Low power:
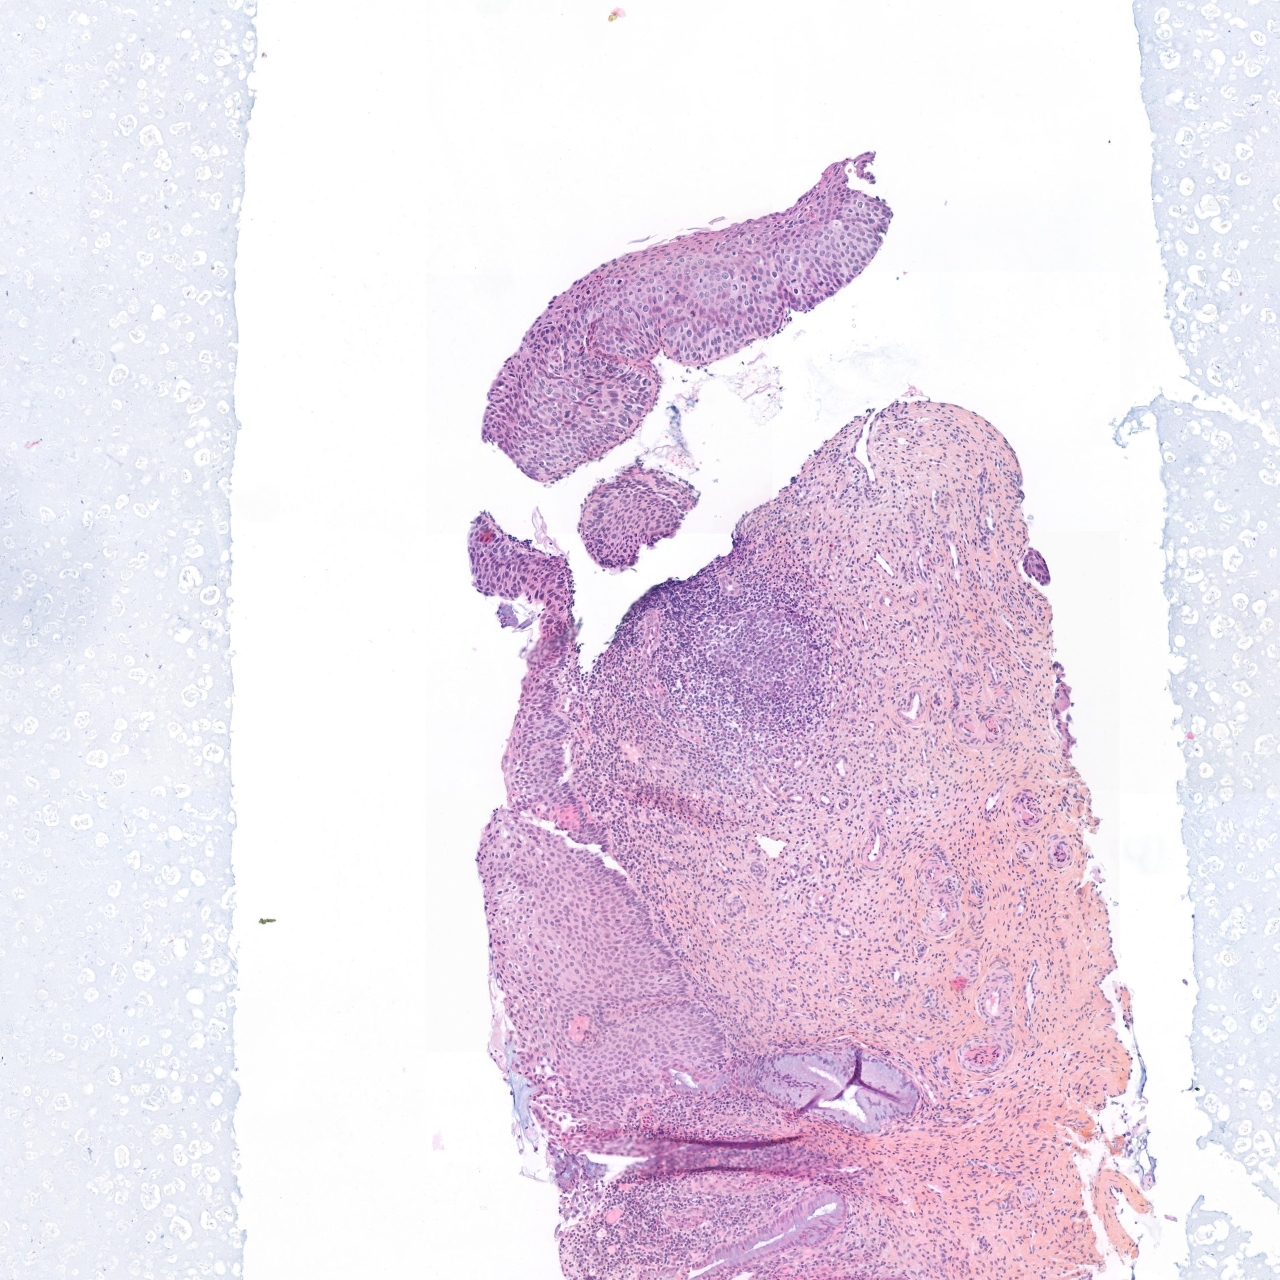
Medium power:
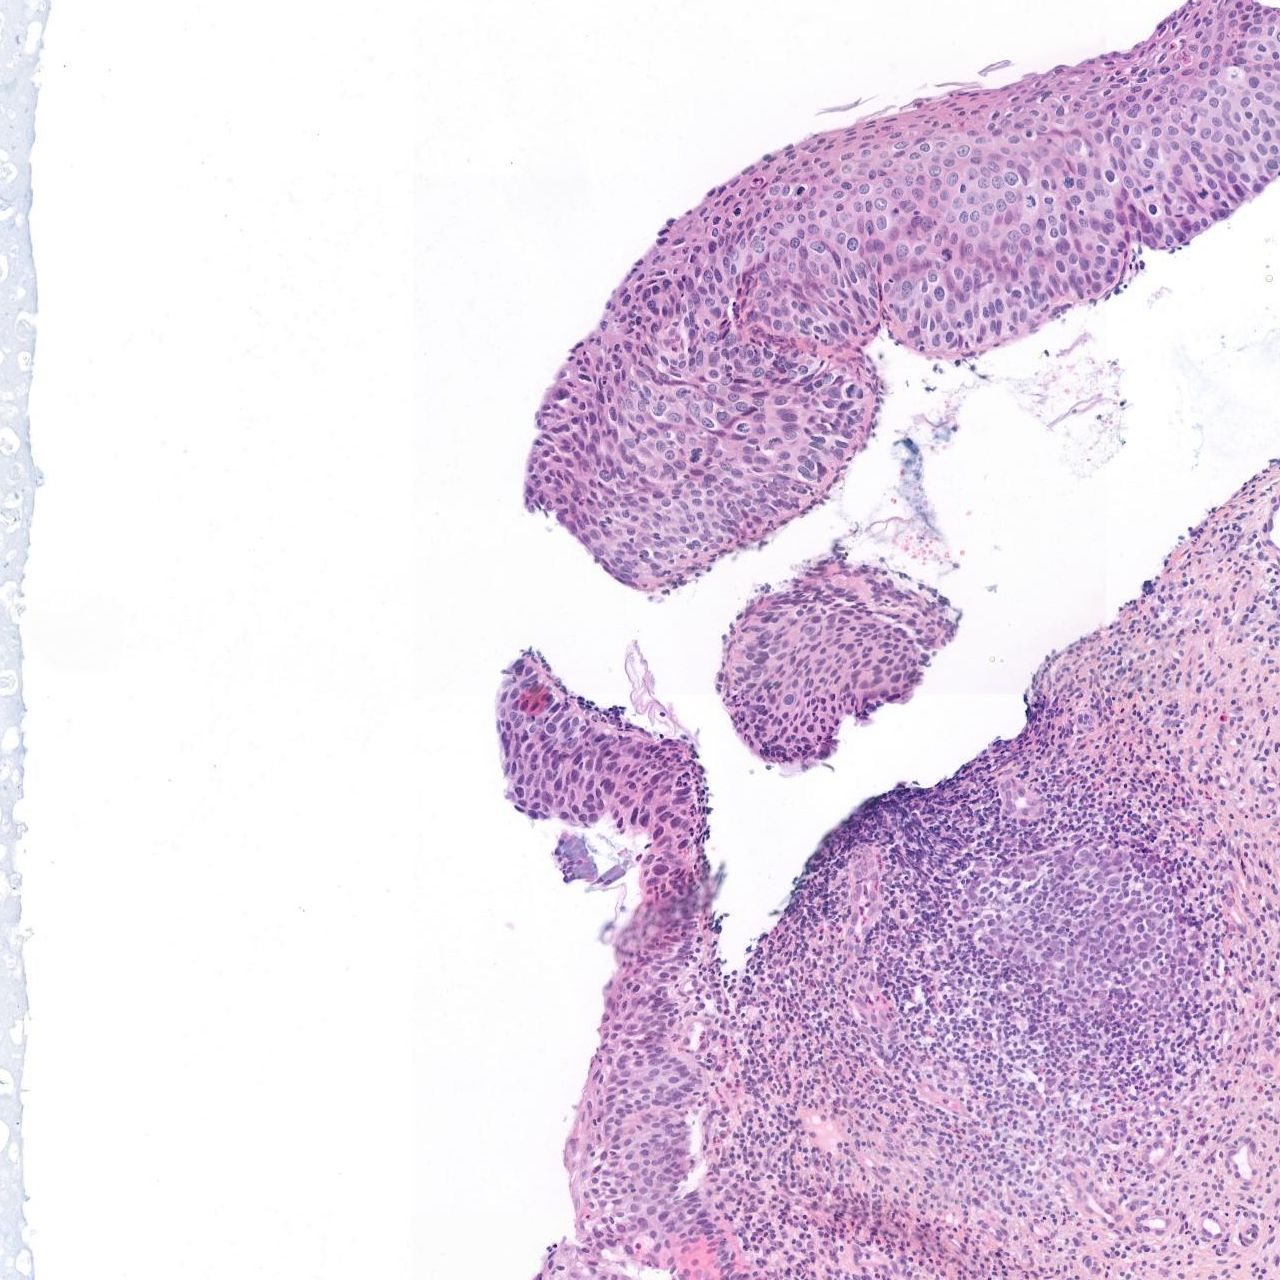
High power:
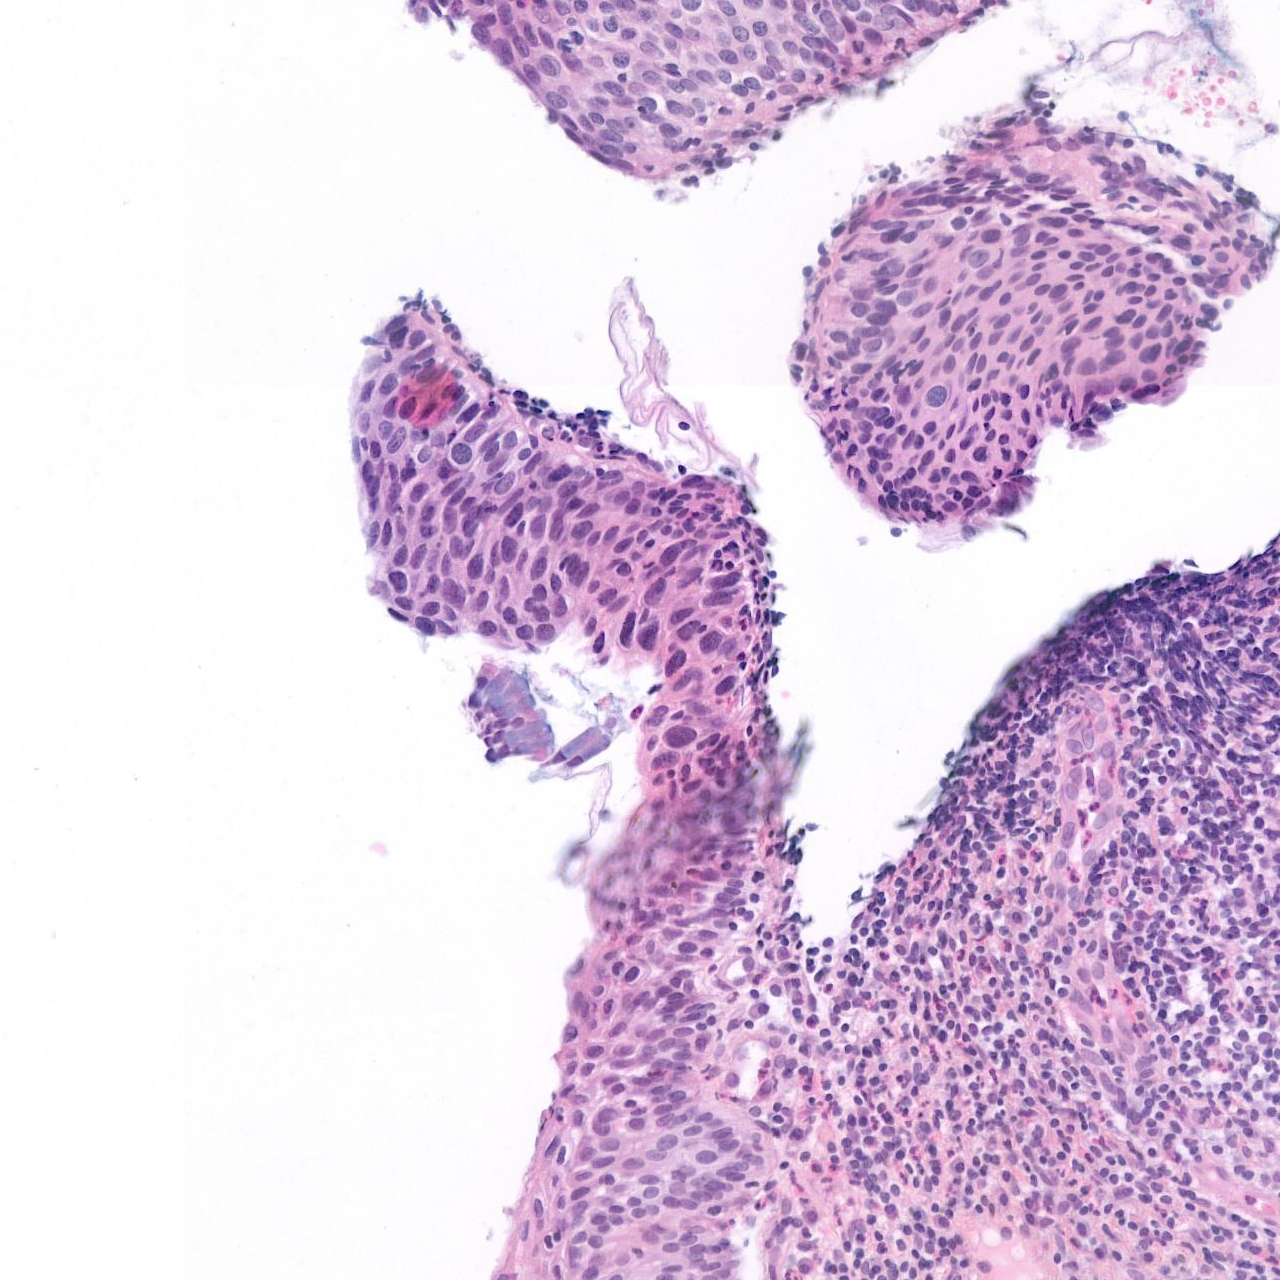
Cervical biopsy.
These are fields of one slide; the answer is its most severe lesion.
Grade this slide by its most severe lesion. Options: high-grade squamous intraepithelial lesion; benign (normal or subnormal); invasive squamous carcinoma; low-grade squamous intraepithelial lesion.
High-grade squamous intraepithelial lesion.